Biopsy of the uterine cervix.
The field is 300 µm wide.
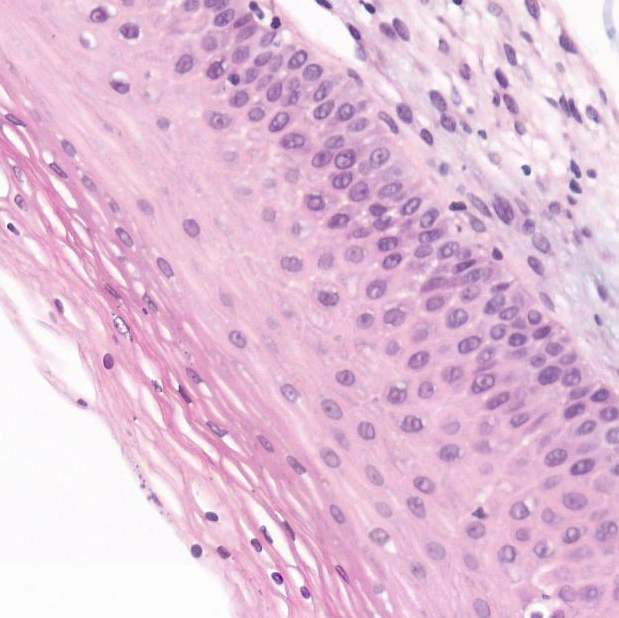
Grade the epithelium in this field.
Benign.